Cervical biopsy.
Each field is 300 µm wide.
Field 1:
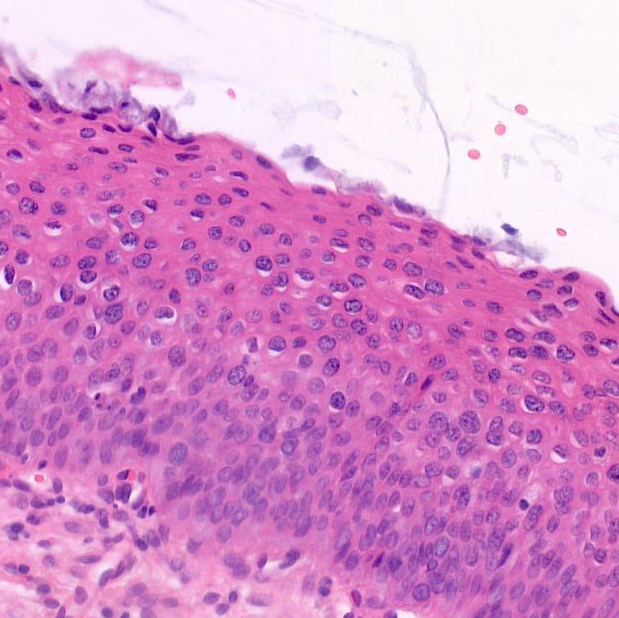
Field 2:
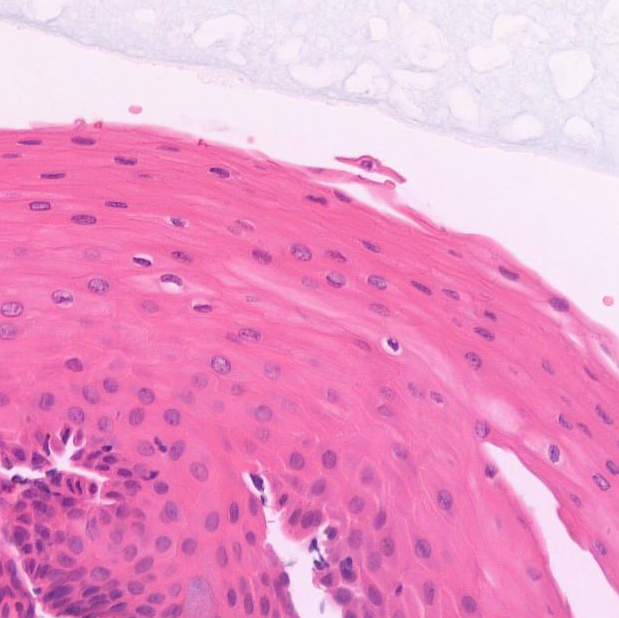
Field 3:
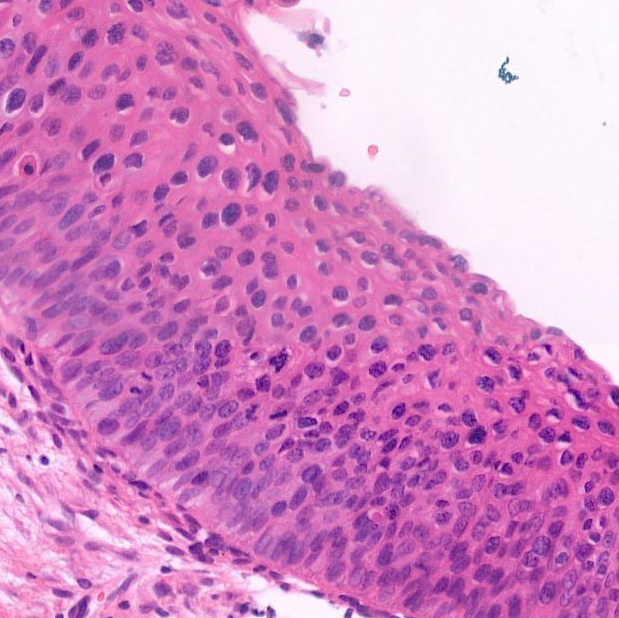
Field 1: high-grade squamous intraepithelial lesion.
Field 2: benign (normal or subnormal).
Field 3: high-grade squamous intraepithelial lesion.